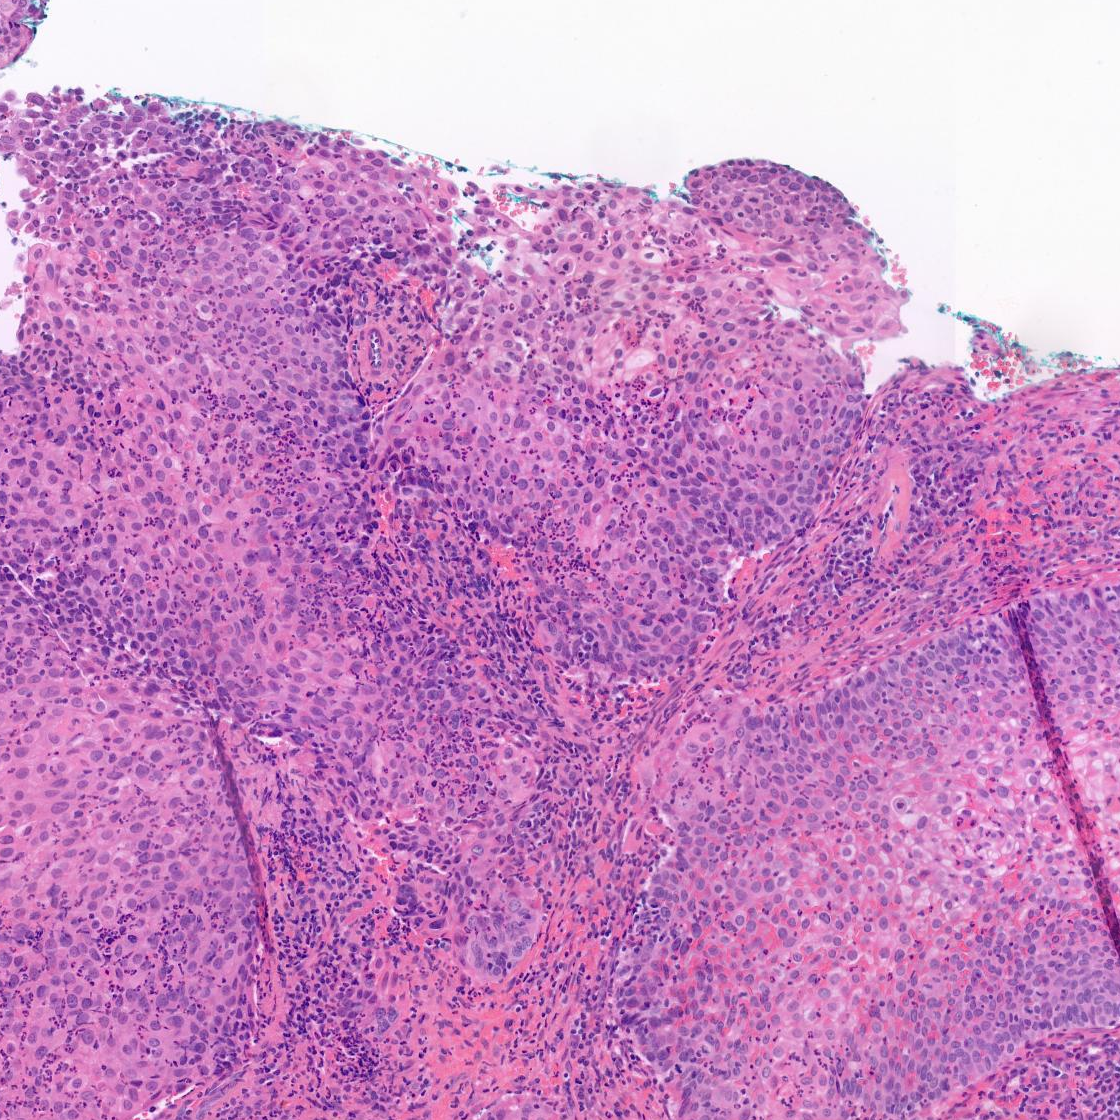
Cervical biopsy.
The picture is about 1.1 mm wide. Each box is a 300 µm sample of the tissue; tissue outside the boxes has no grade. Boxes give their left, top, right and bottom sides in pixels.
Invasive squamous carcinoma: left=342, top=704, right=651, bottom=1013